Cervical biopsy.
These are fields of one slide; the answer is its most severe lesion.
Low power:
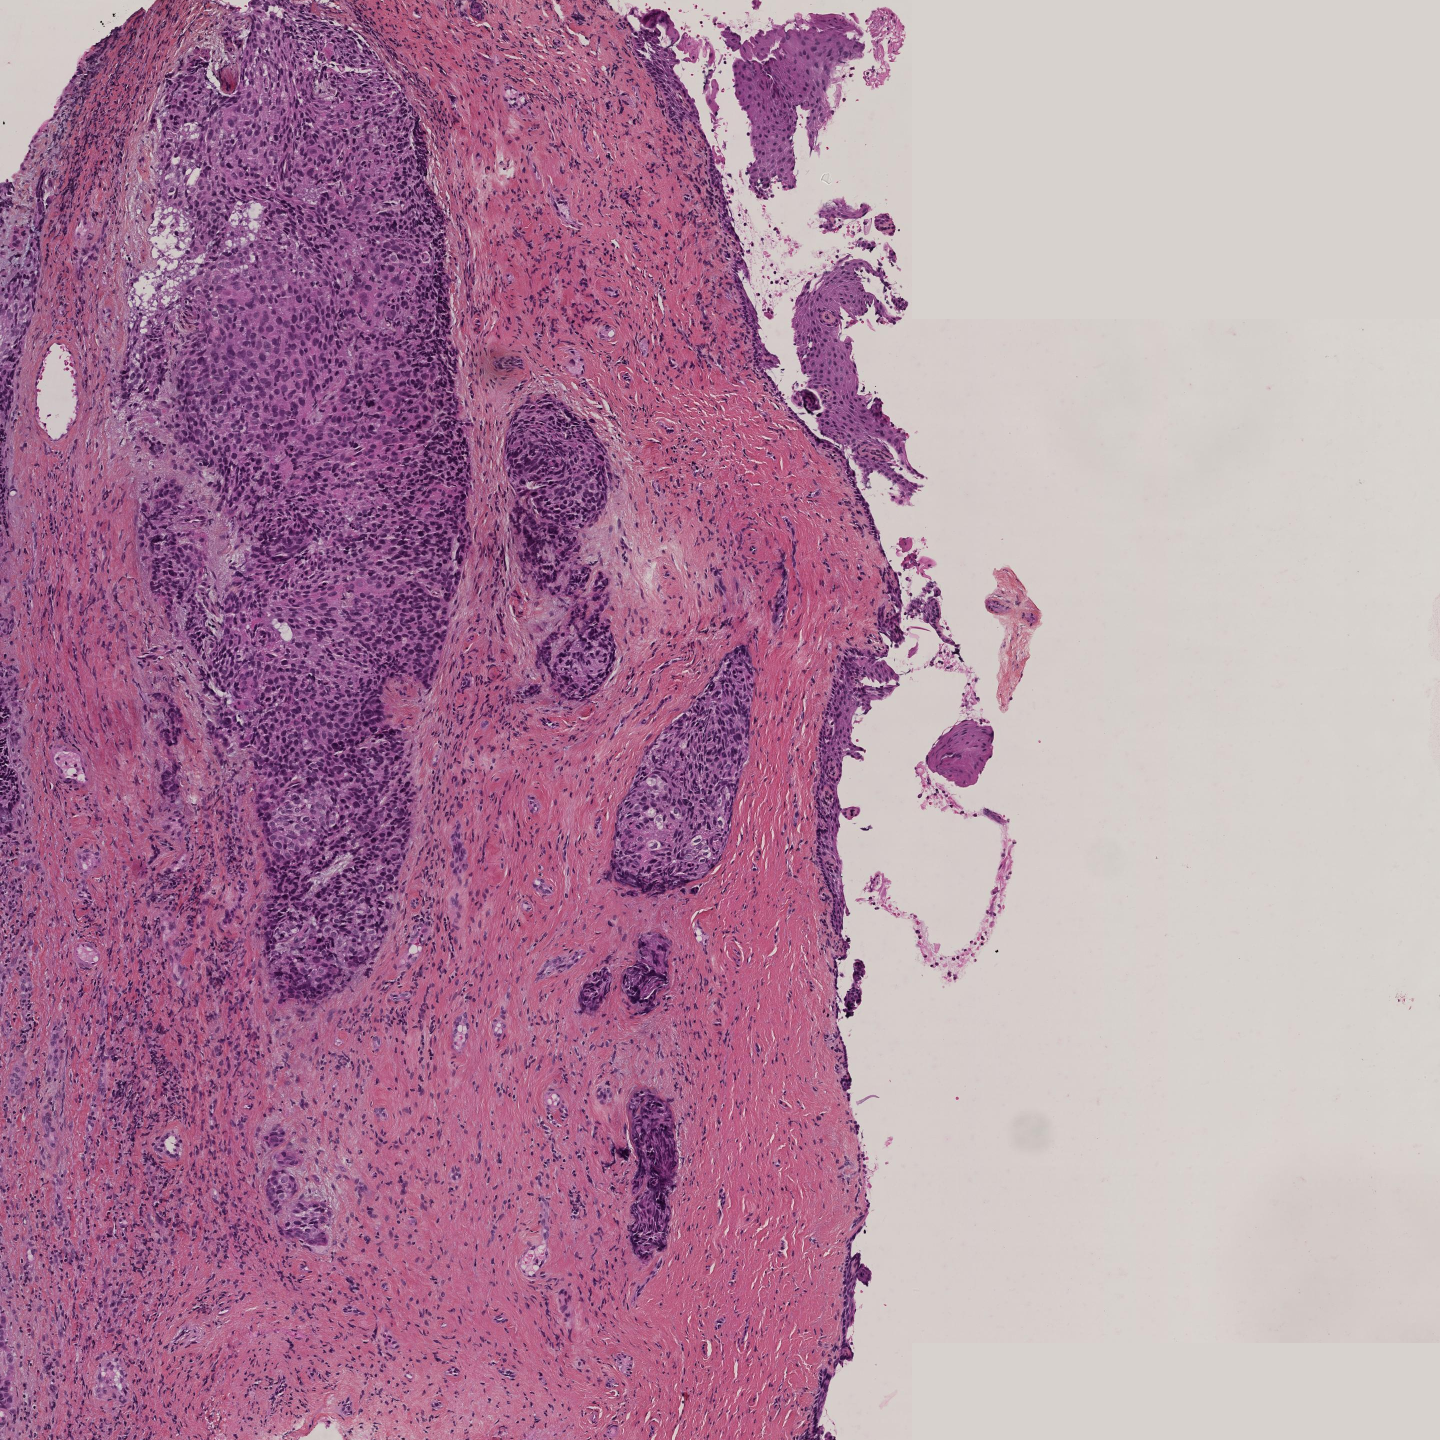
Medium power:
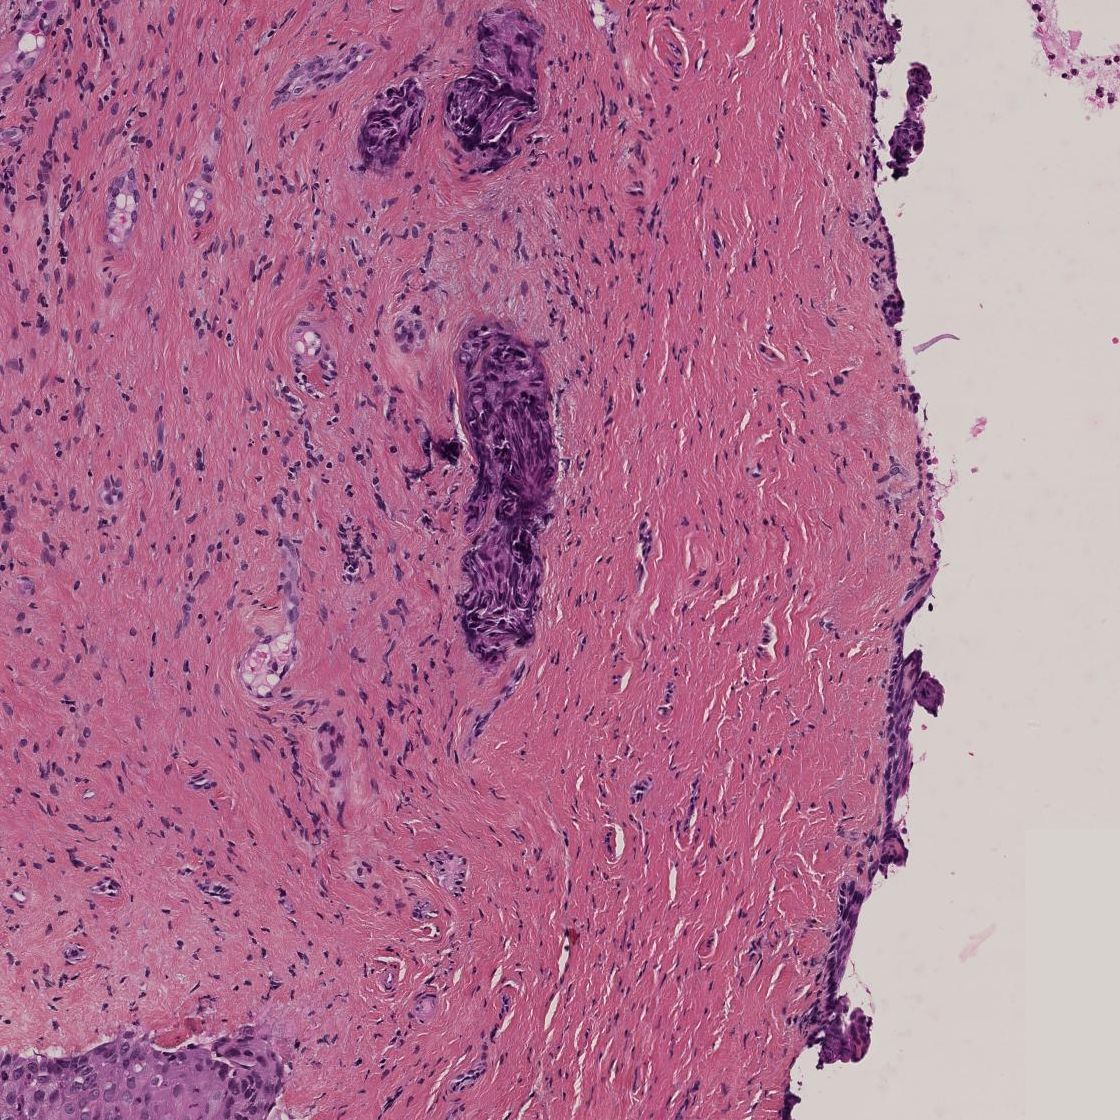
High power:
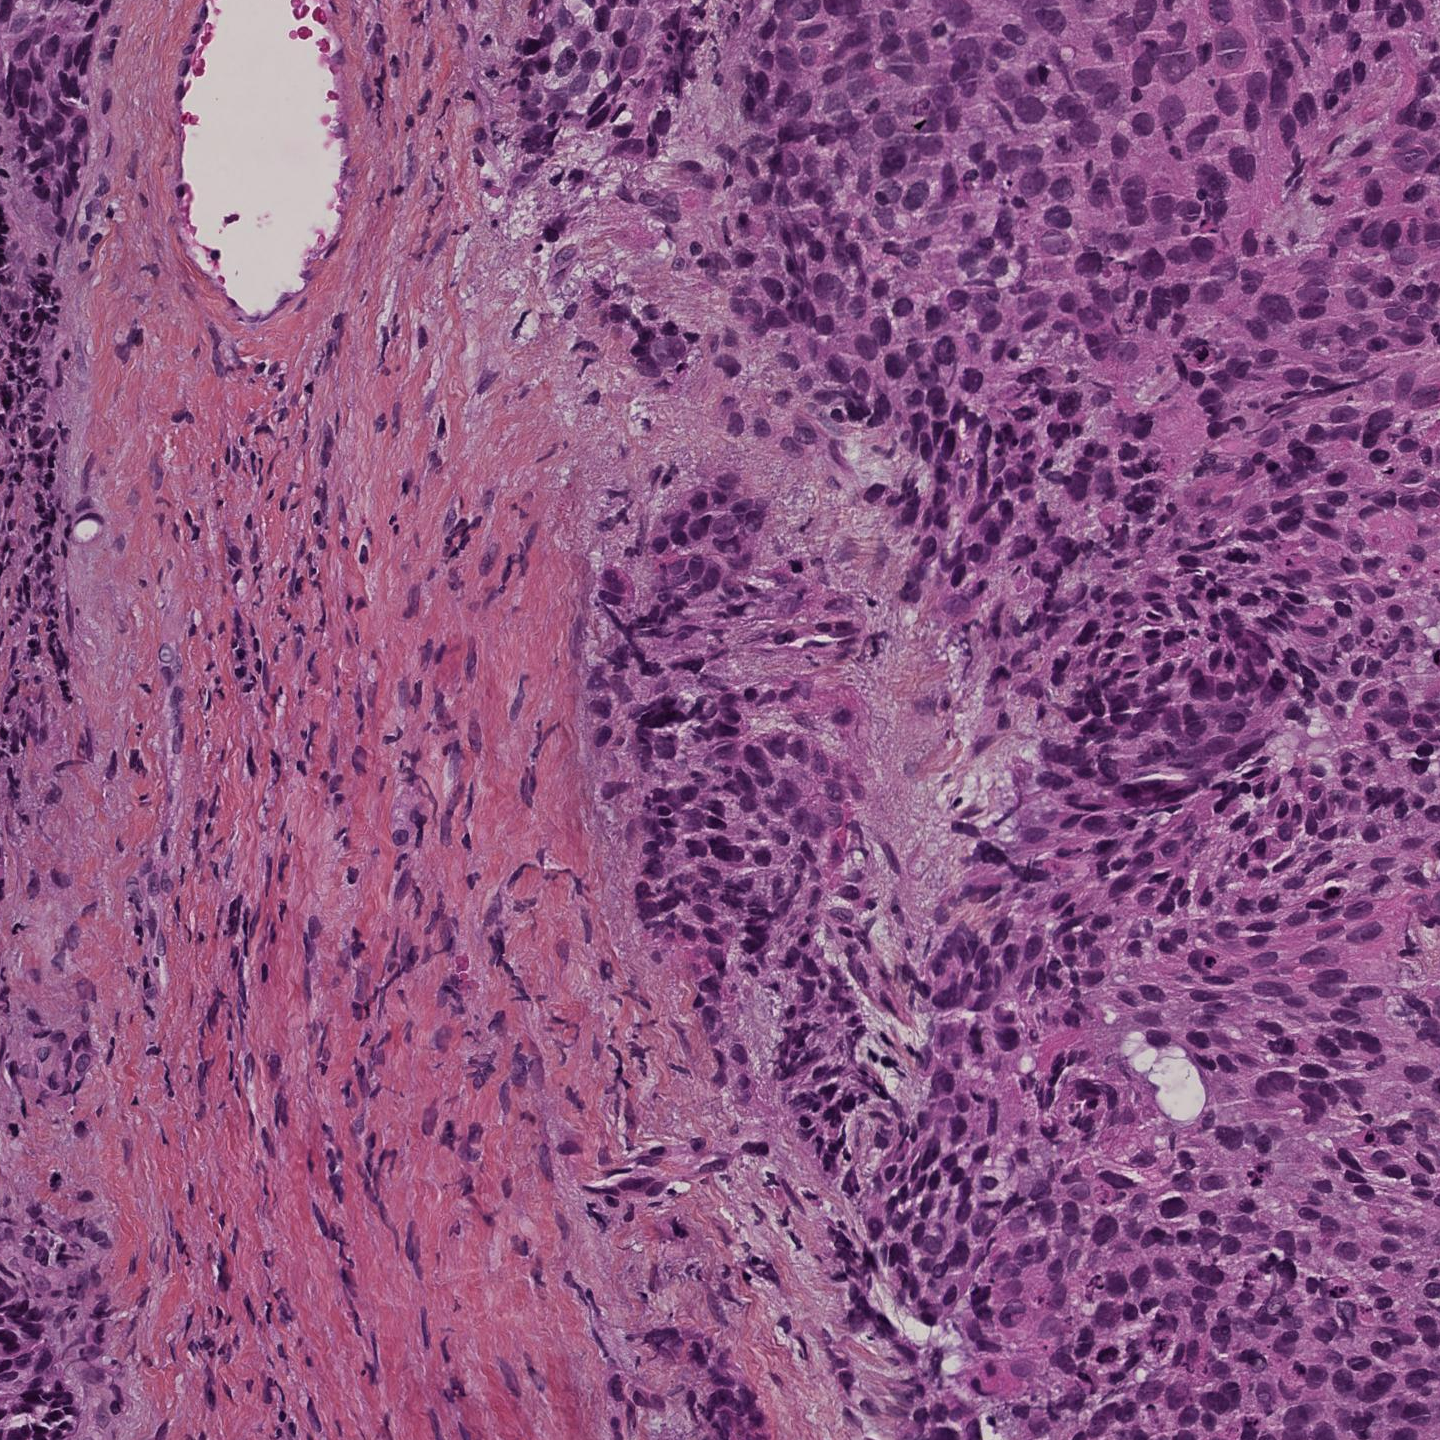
Most severe finding on the slide: invasive cancer (squamous carcinoma).